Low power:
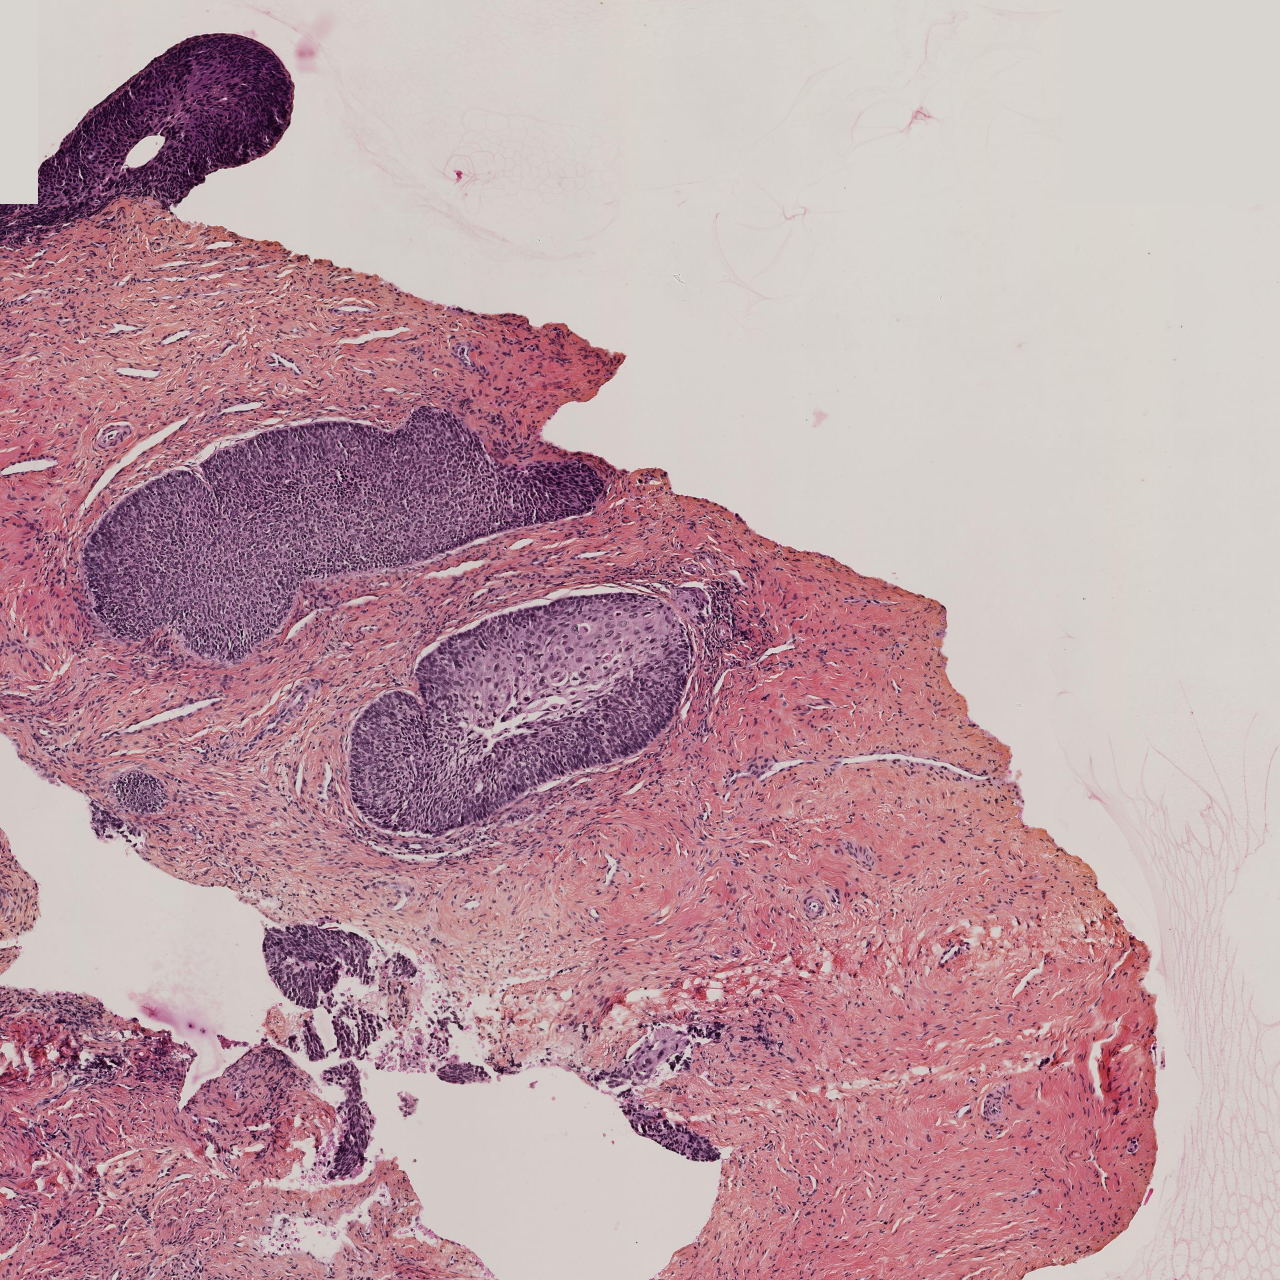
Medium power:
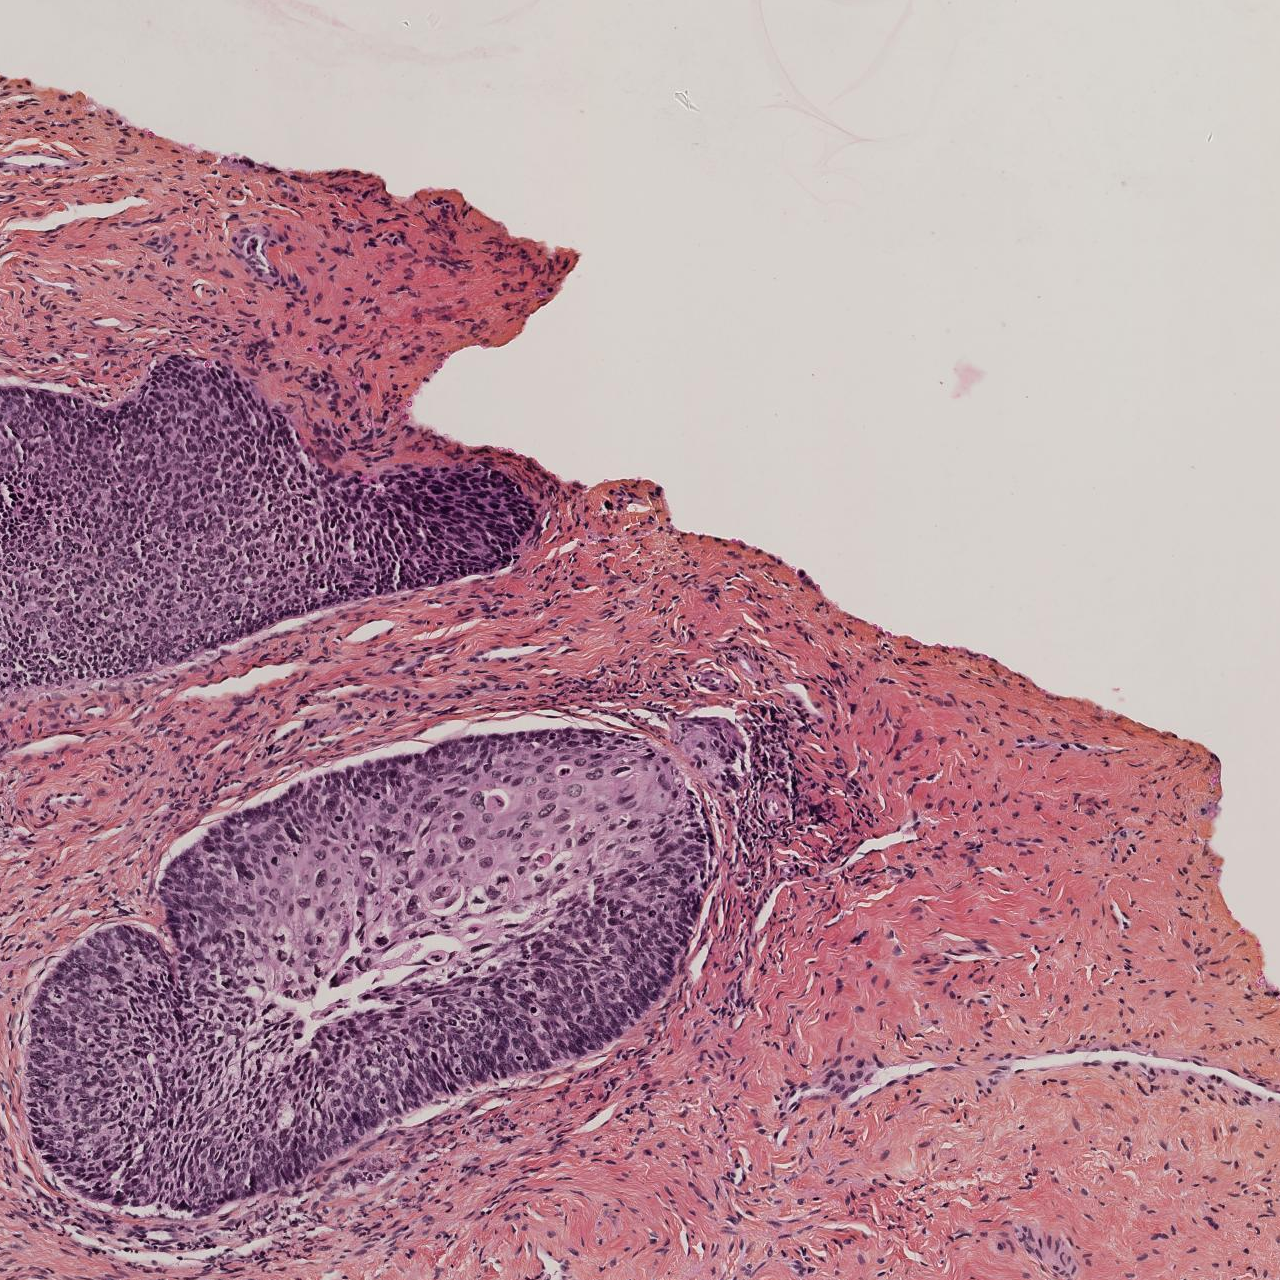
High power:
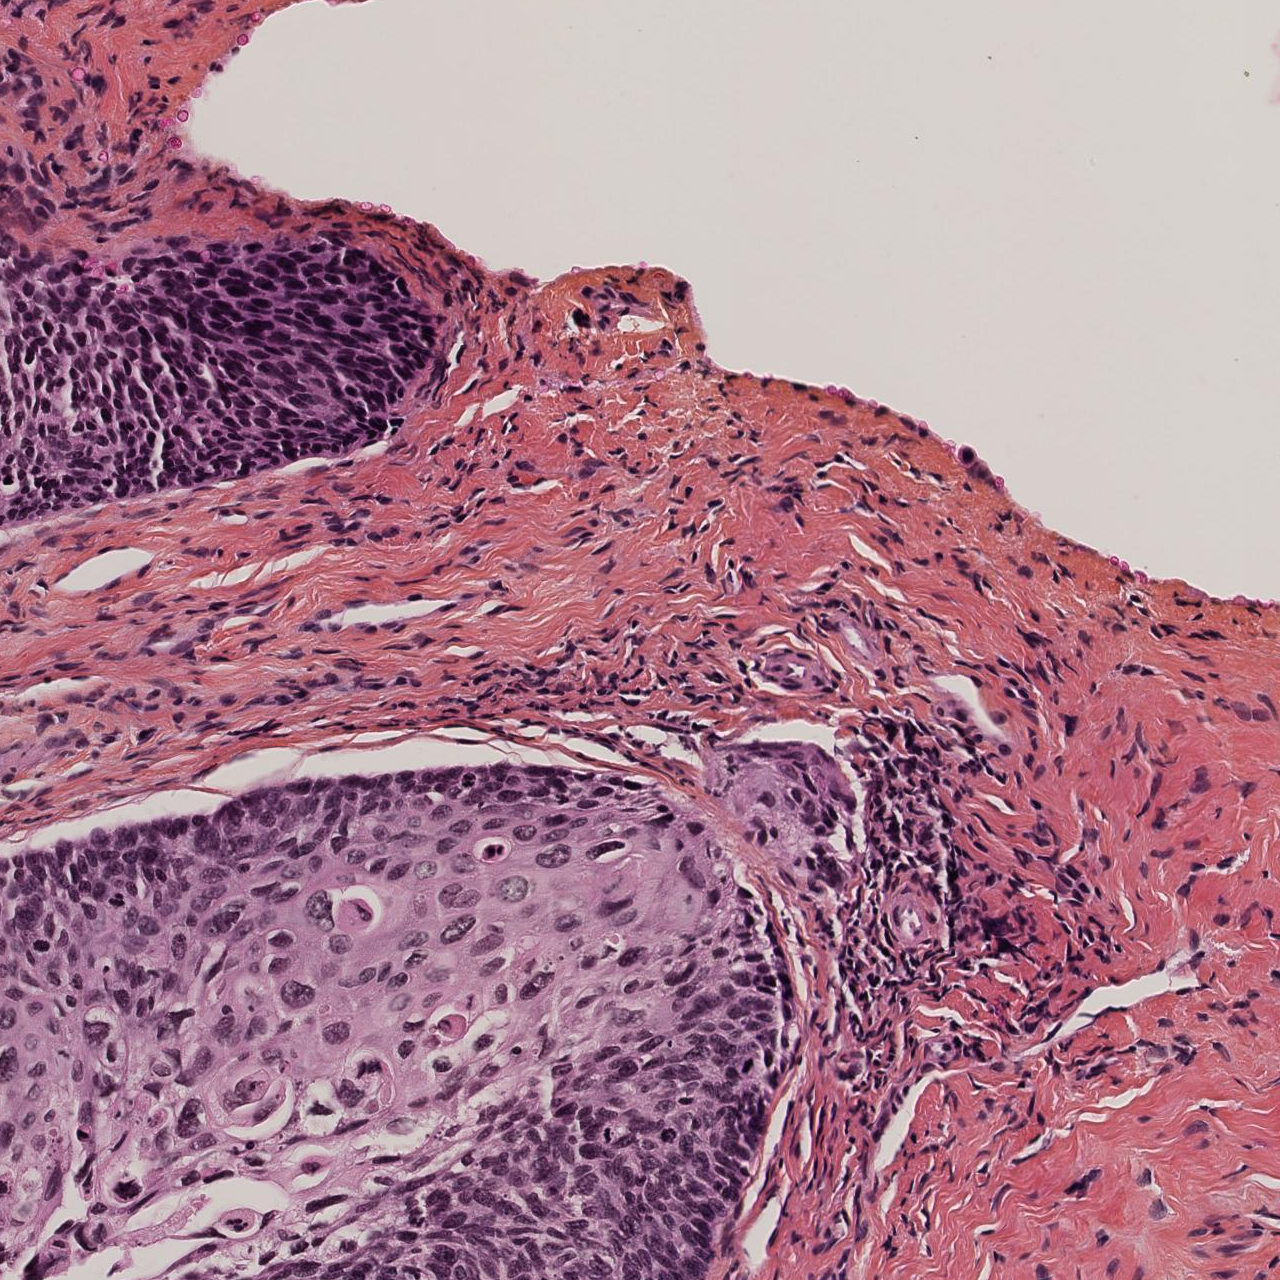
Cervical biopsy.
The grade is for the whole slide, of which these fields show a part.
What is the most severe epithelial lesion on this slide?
Invasive cancer (squamous carcinoma).